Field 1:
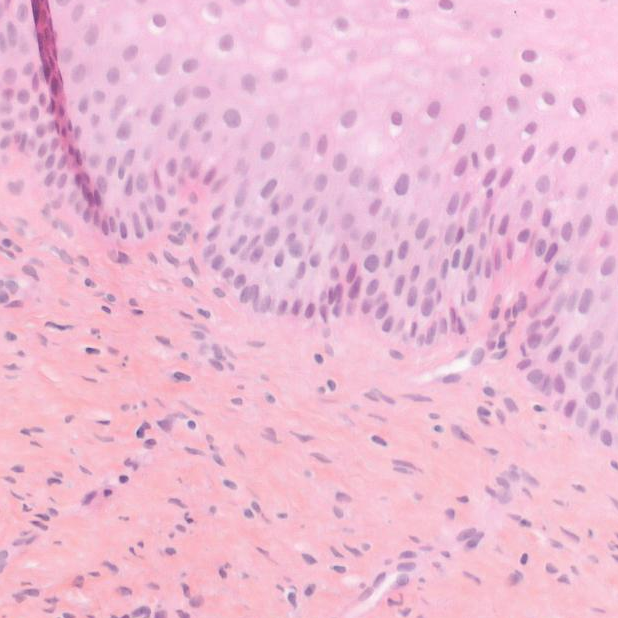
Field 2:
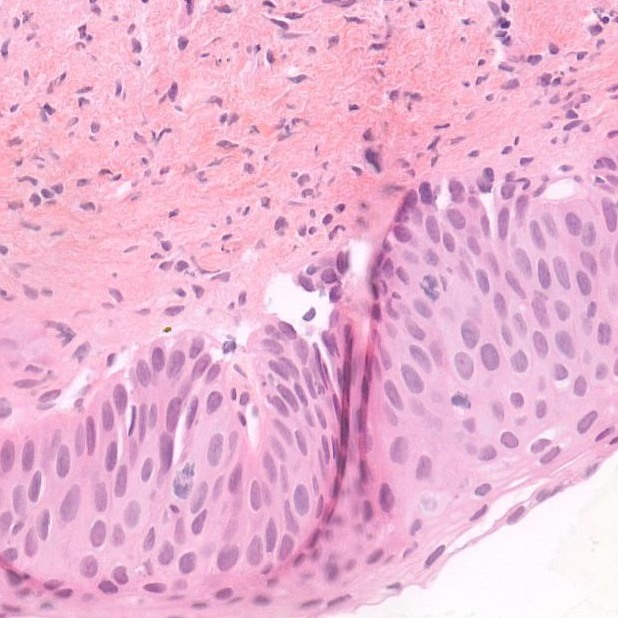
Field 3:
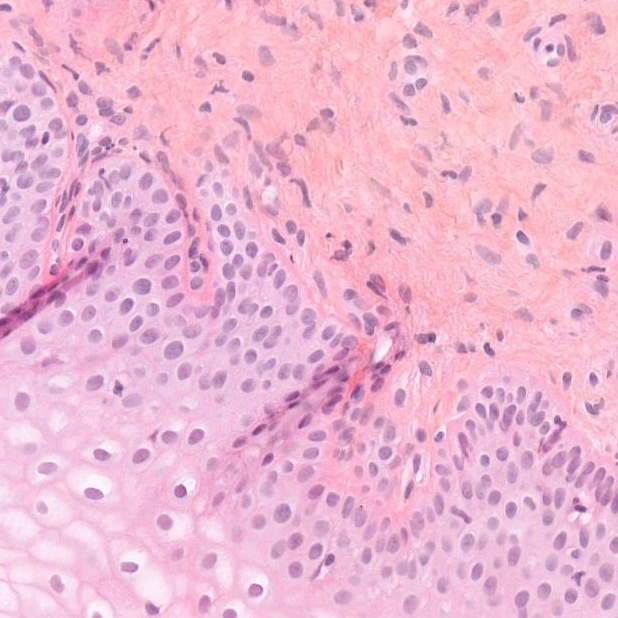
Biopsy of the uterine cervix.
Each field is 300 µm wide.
Field 1: benign.
Field 2: high-grade squamous intraepithelial lesion.
Field 3: benign.